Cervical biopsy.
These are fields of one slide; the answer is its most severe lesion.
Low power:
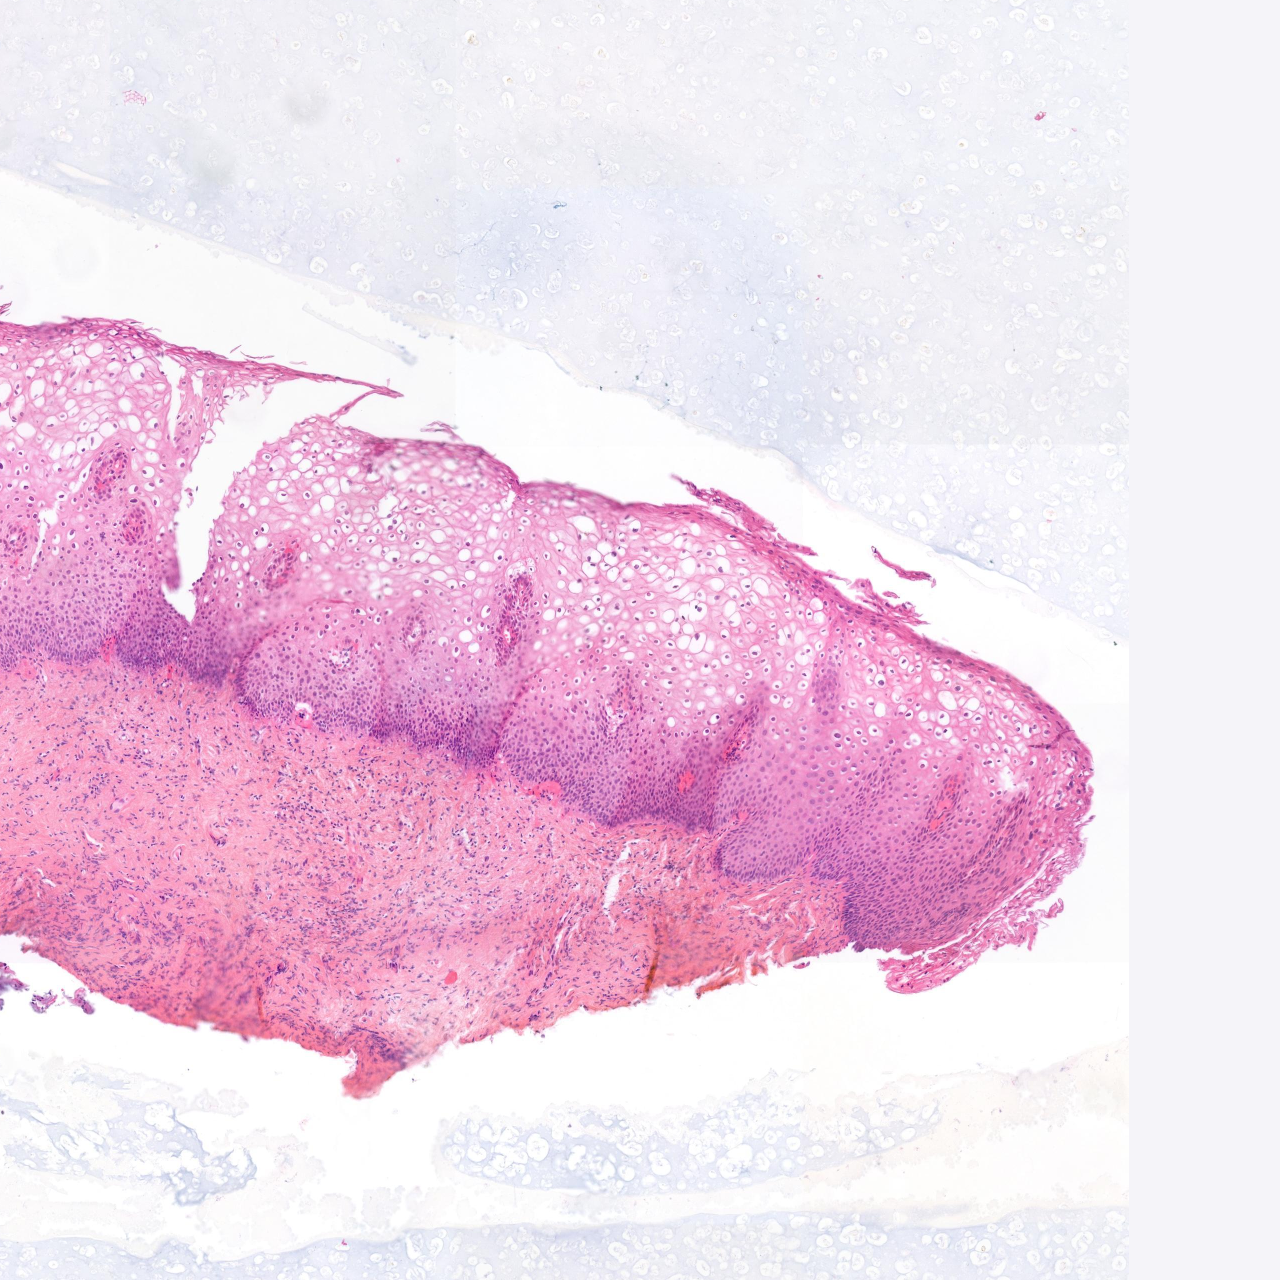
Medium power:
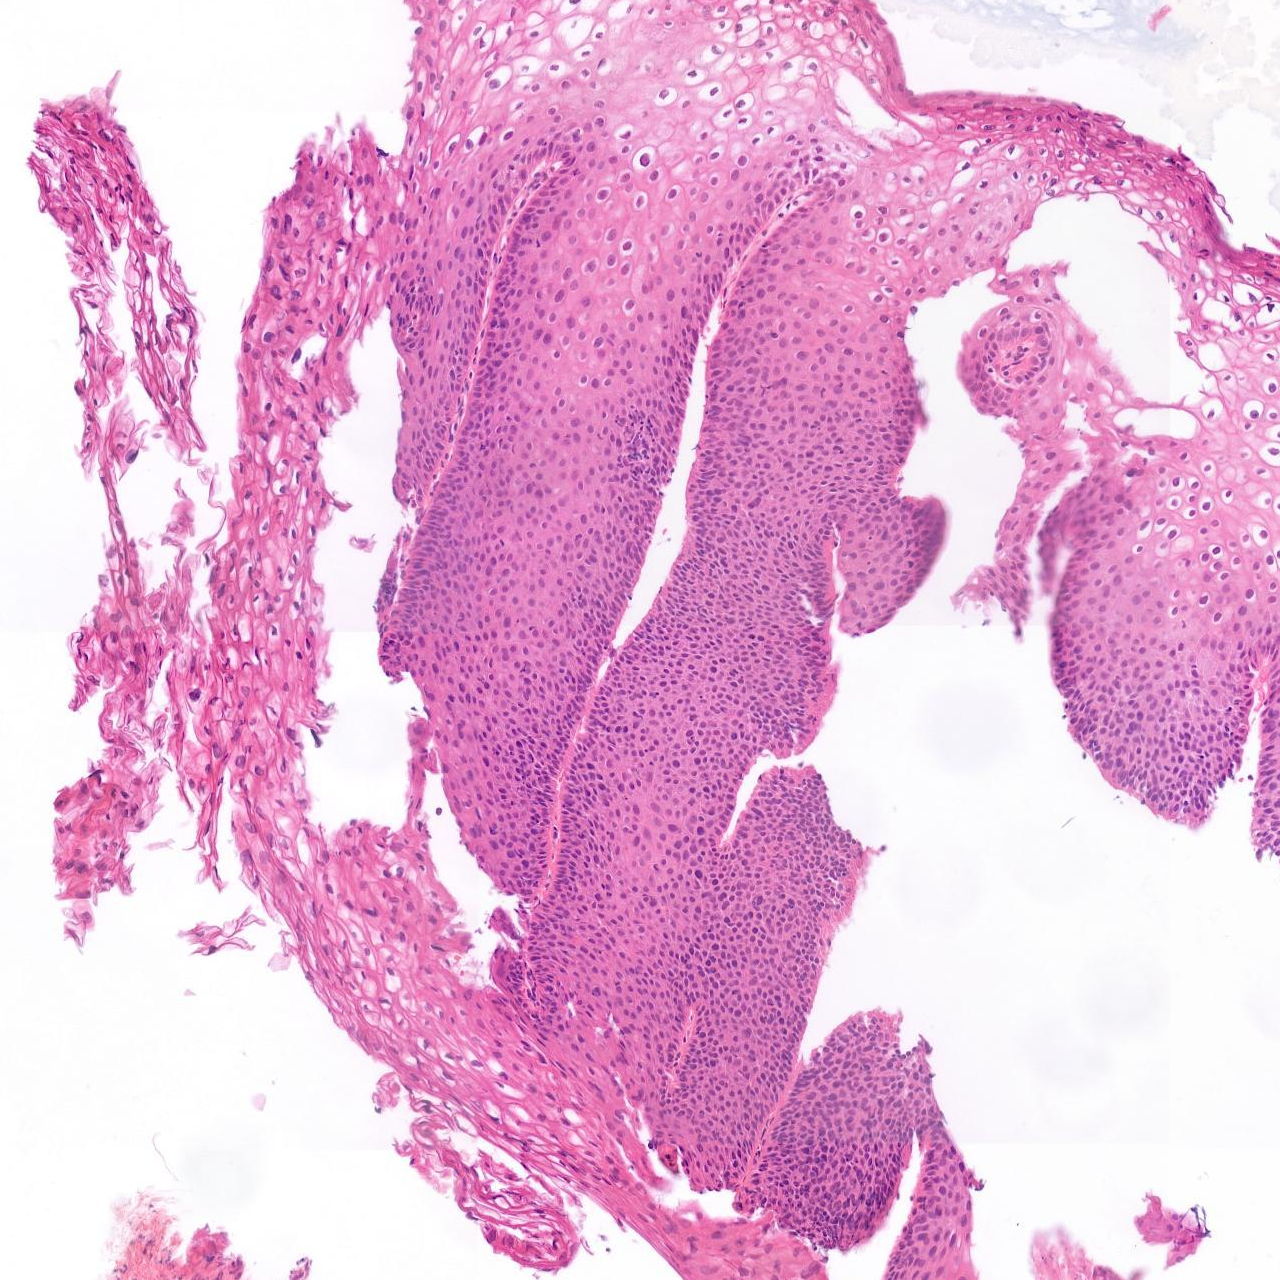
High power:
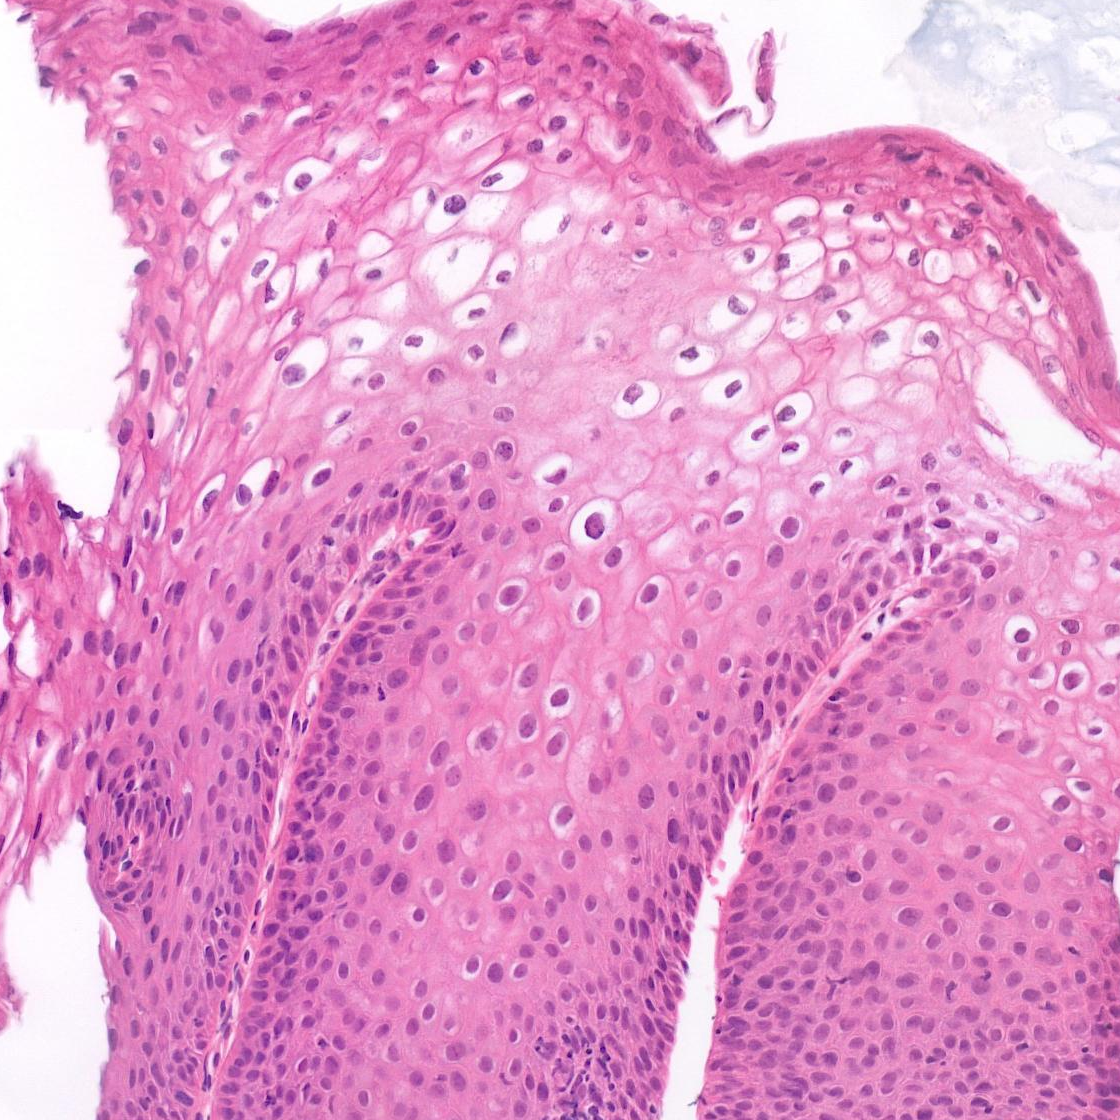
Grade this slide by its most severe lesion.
Slide grade: low-grade squamous intraepithelial lesion.